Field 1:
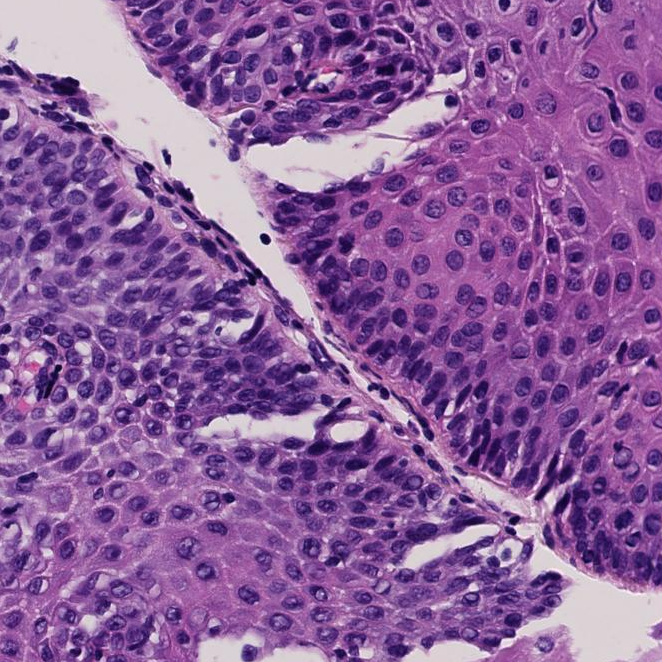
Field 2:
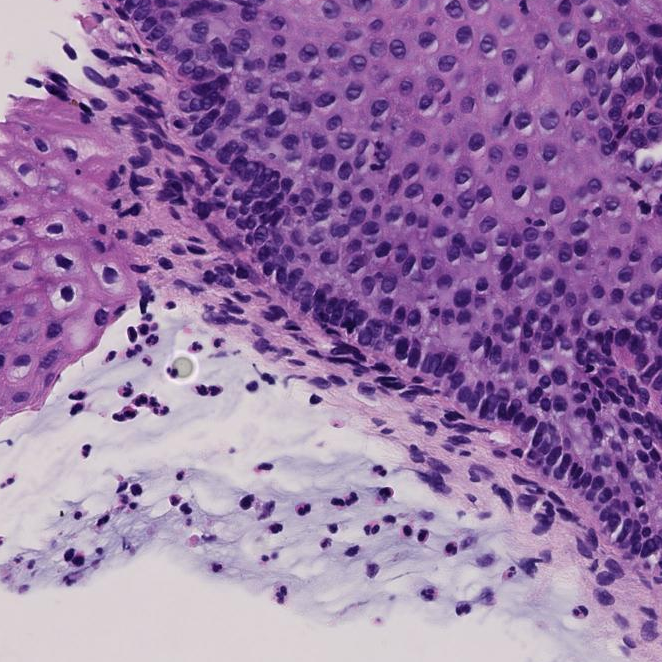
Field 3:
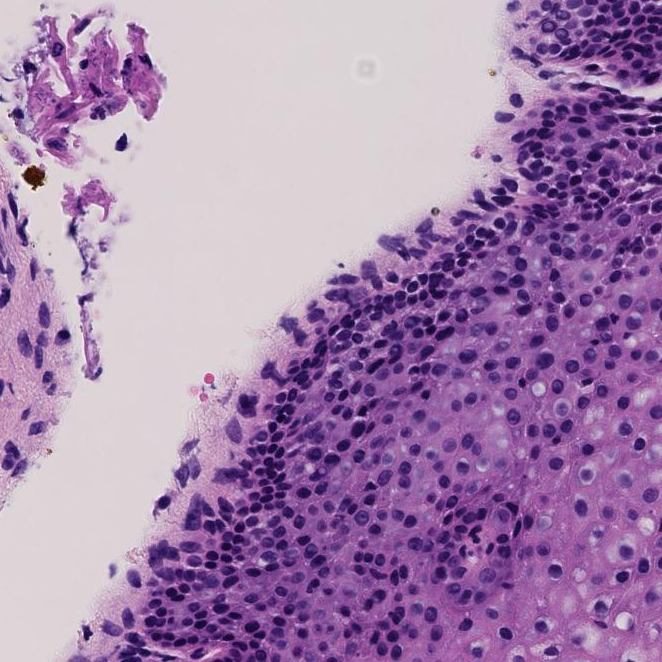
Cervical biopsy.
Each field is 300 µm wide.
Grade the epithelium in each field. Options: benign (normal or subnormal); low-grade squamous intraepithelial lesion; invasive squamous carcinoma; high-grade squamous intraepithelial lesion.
Field 1: benign (normal or subnormal).
Field 2: benign (normal or subnormal).
Field 3: benign (normal or subnormal).